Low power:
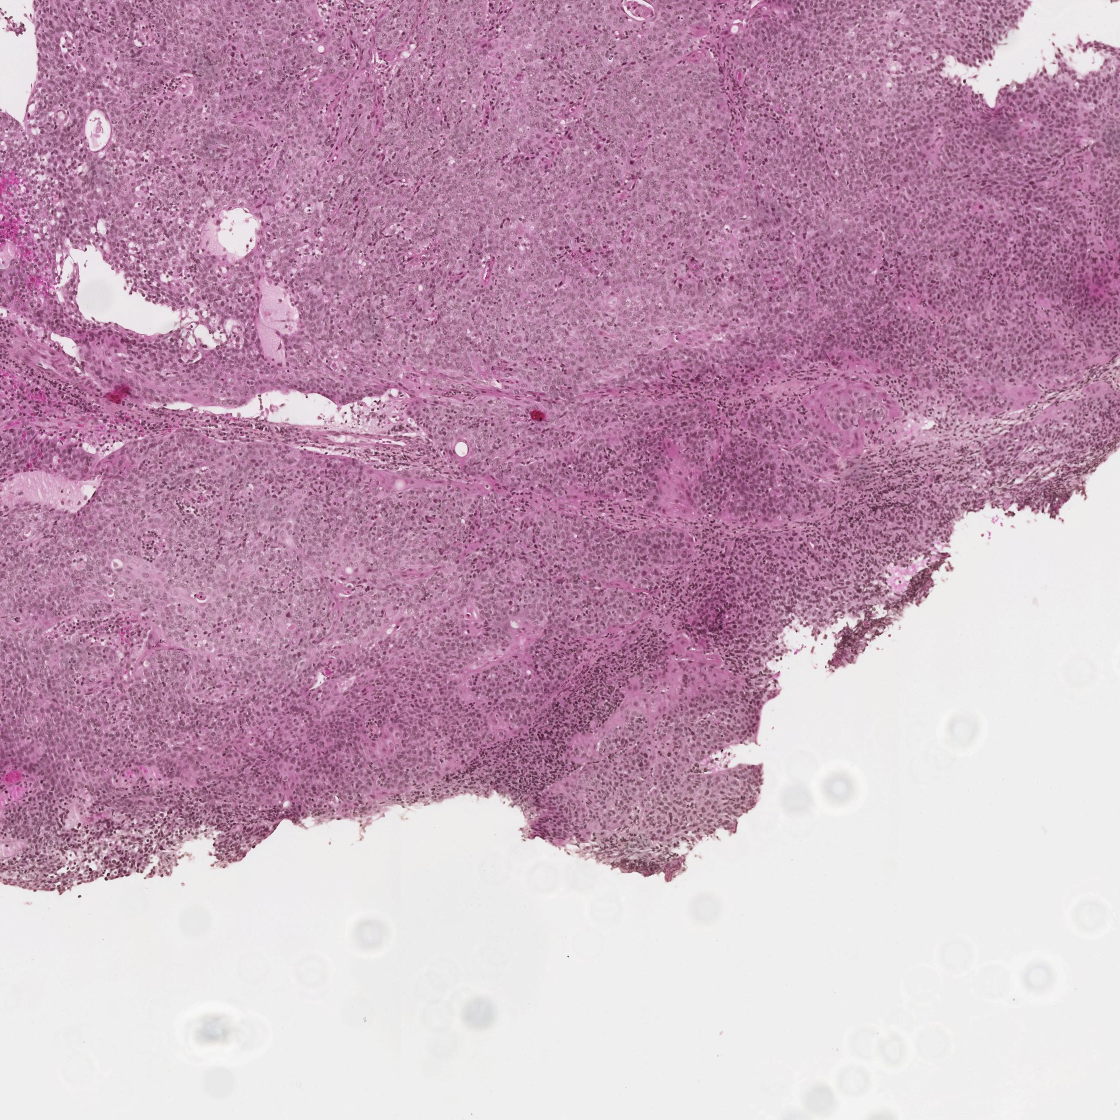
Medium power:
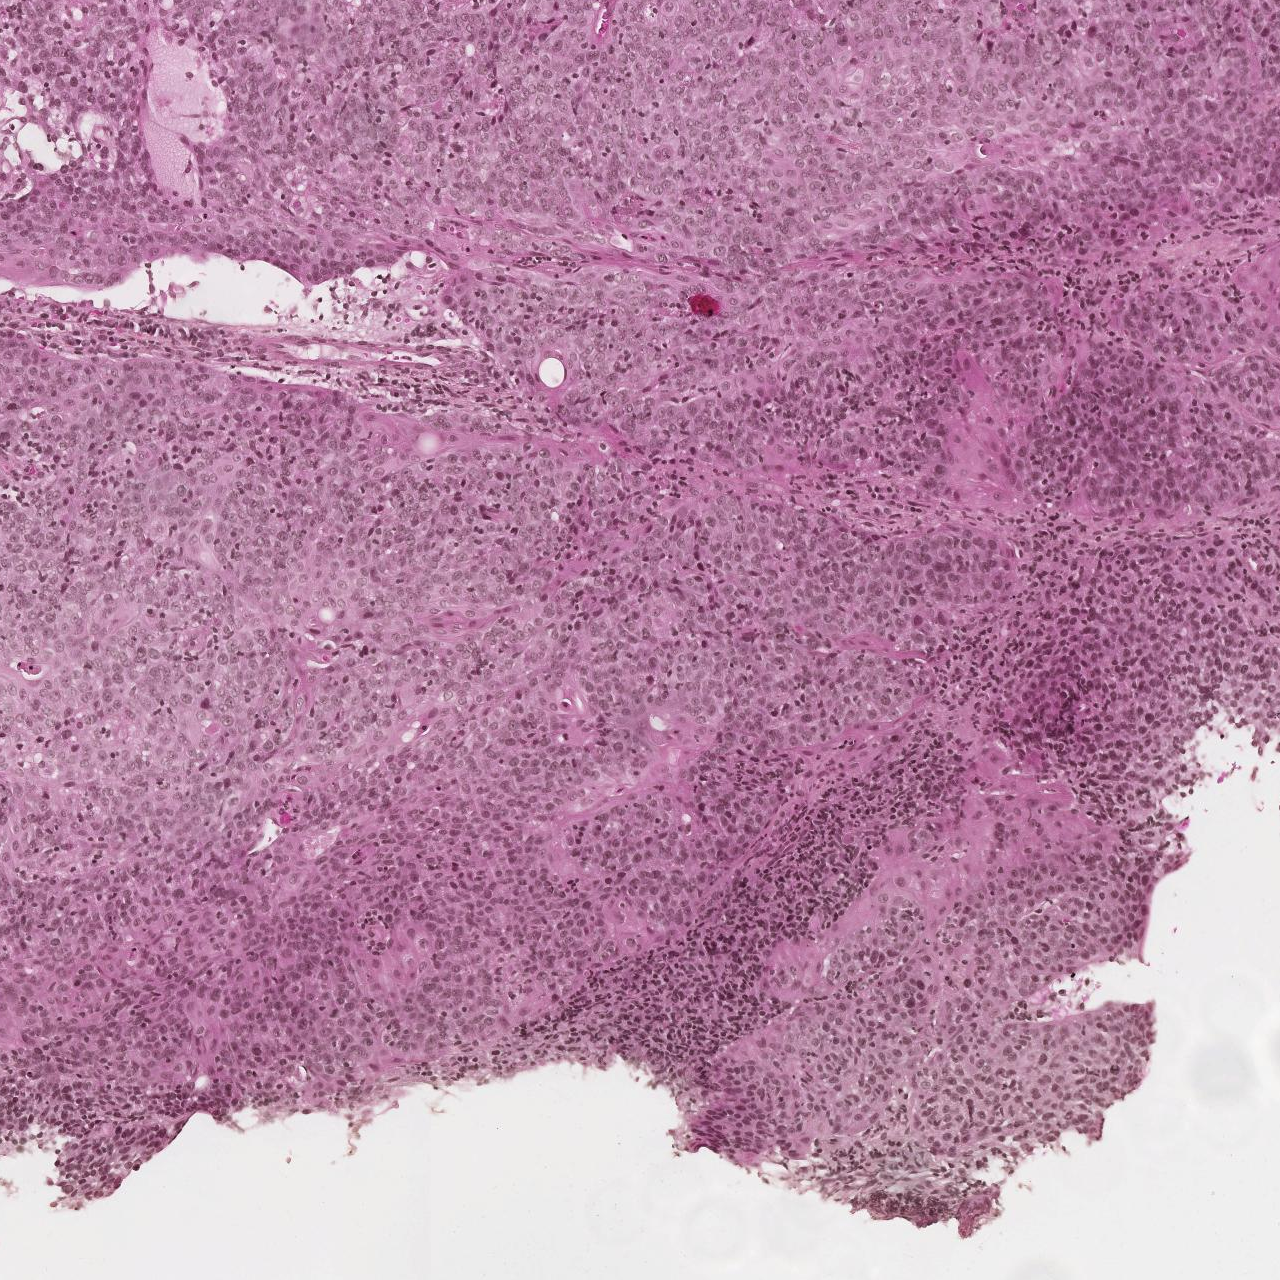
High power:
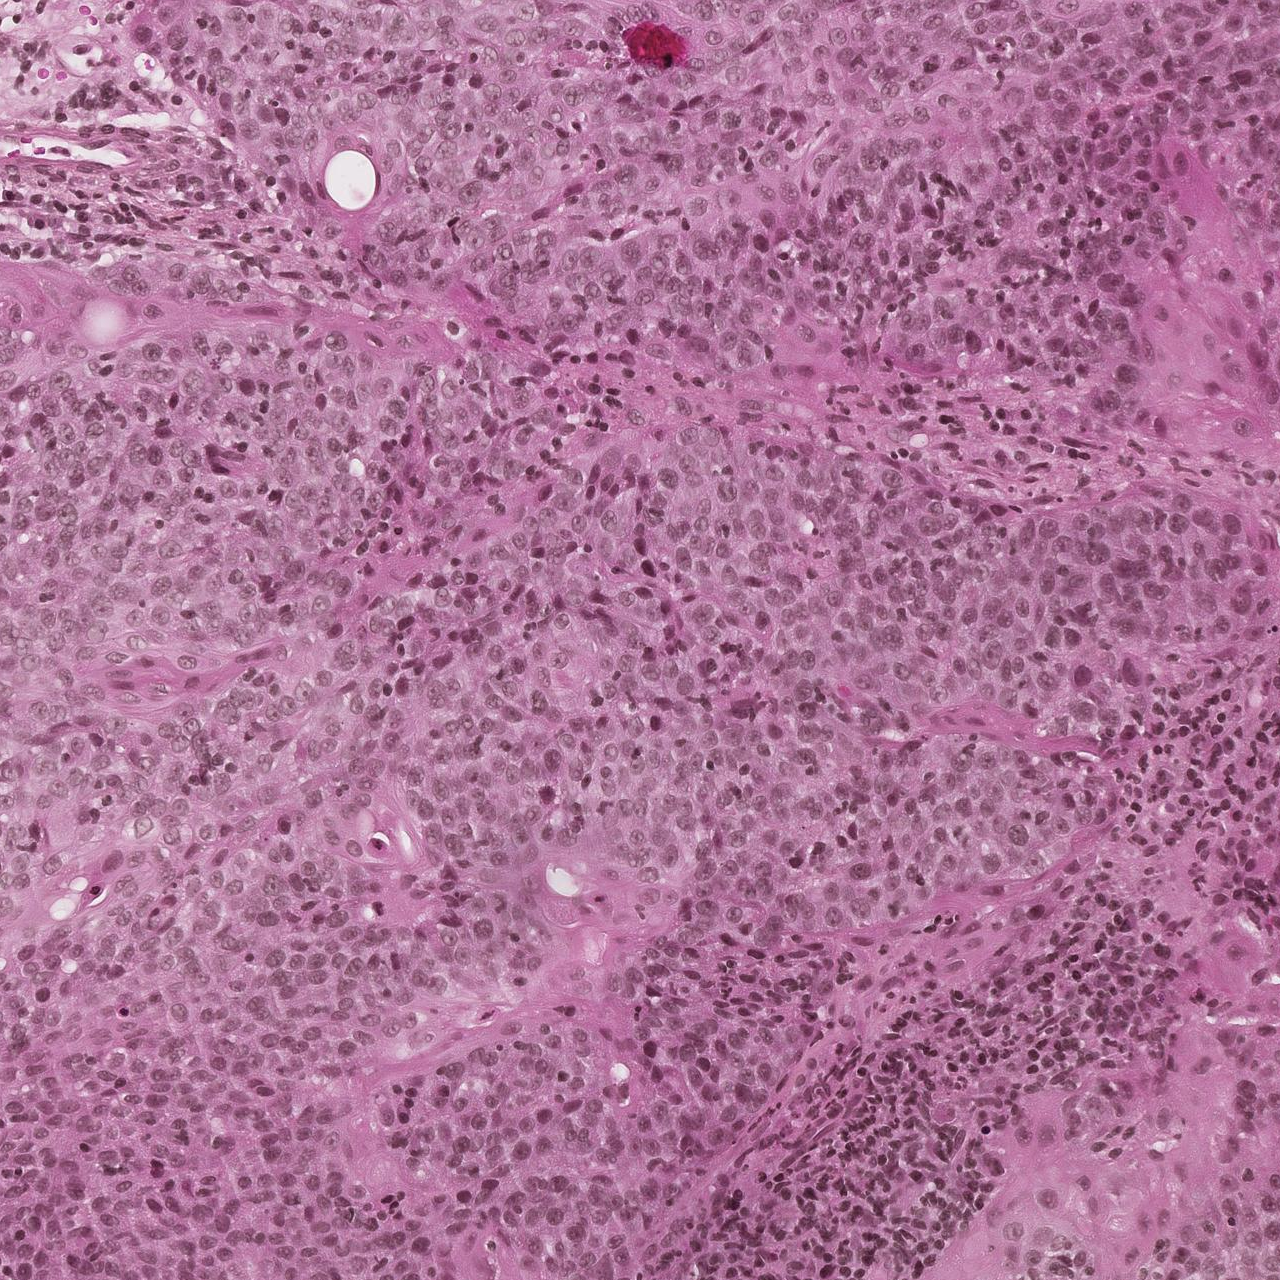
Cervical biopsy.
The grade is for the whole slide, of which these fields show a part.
Invasive cancer (squamous carcinoma).